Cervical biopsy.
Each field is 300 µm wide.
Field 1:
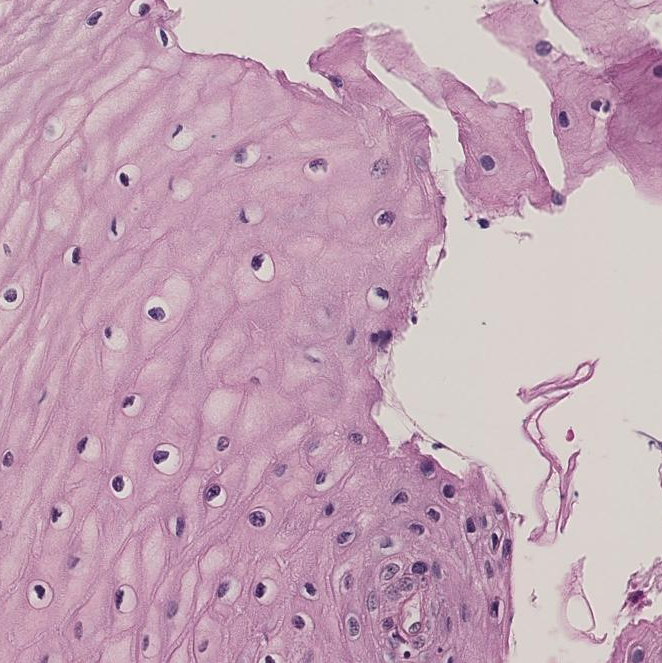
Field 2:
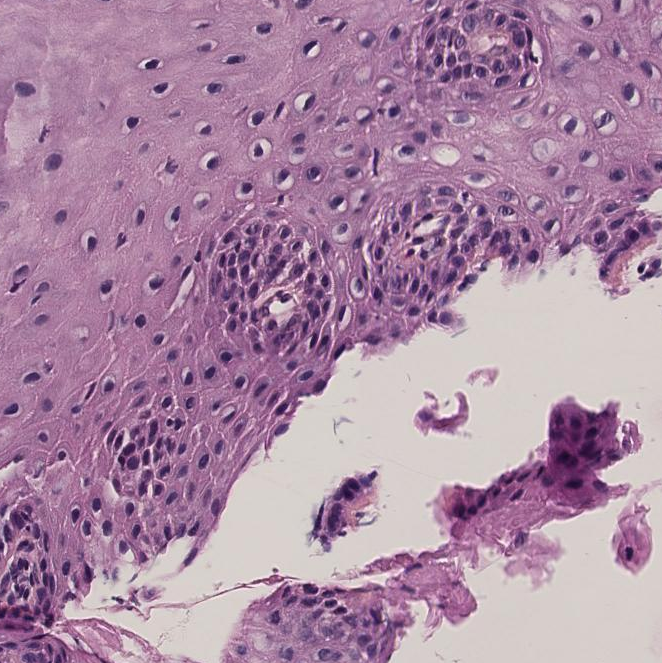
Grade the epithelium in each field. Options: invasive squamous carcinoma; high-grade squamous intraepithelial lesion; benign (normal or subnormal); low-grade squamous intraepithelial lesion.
Field 1: benign (normal or subnormal).
Field 2: benign (normal or subnormal).